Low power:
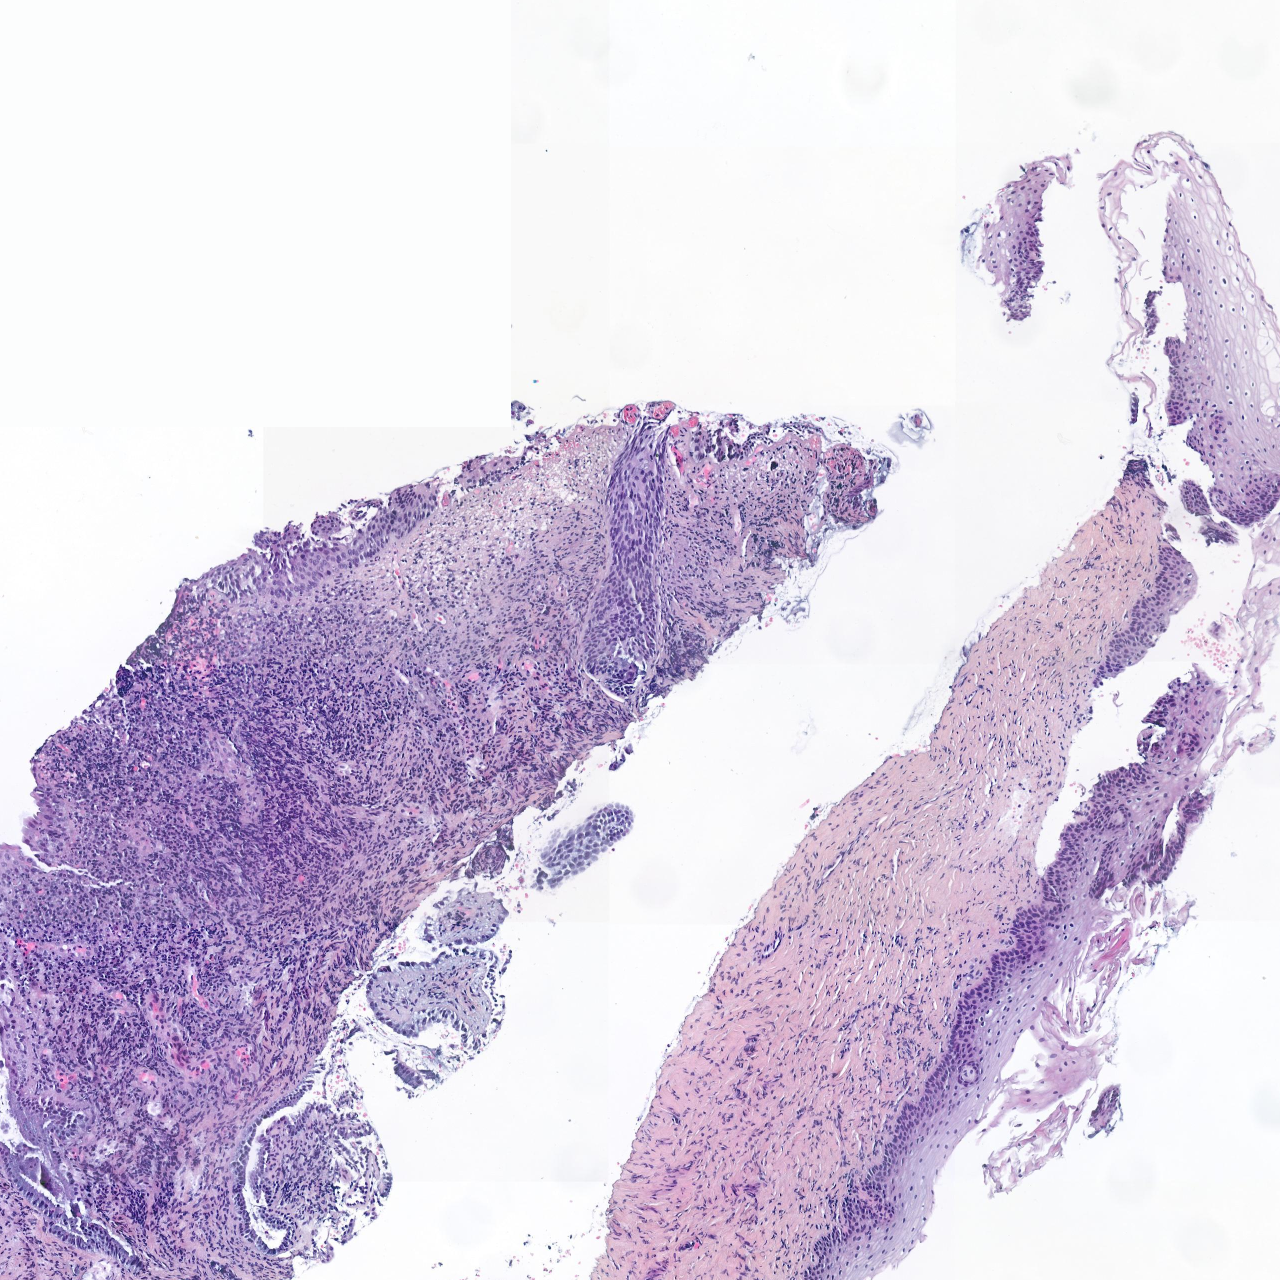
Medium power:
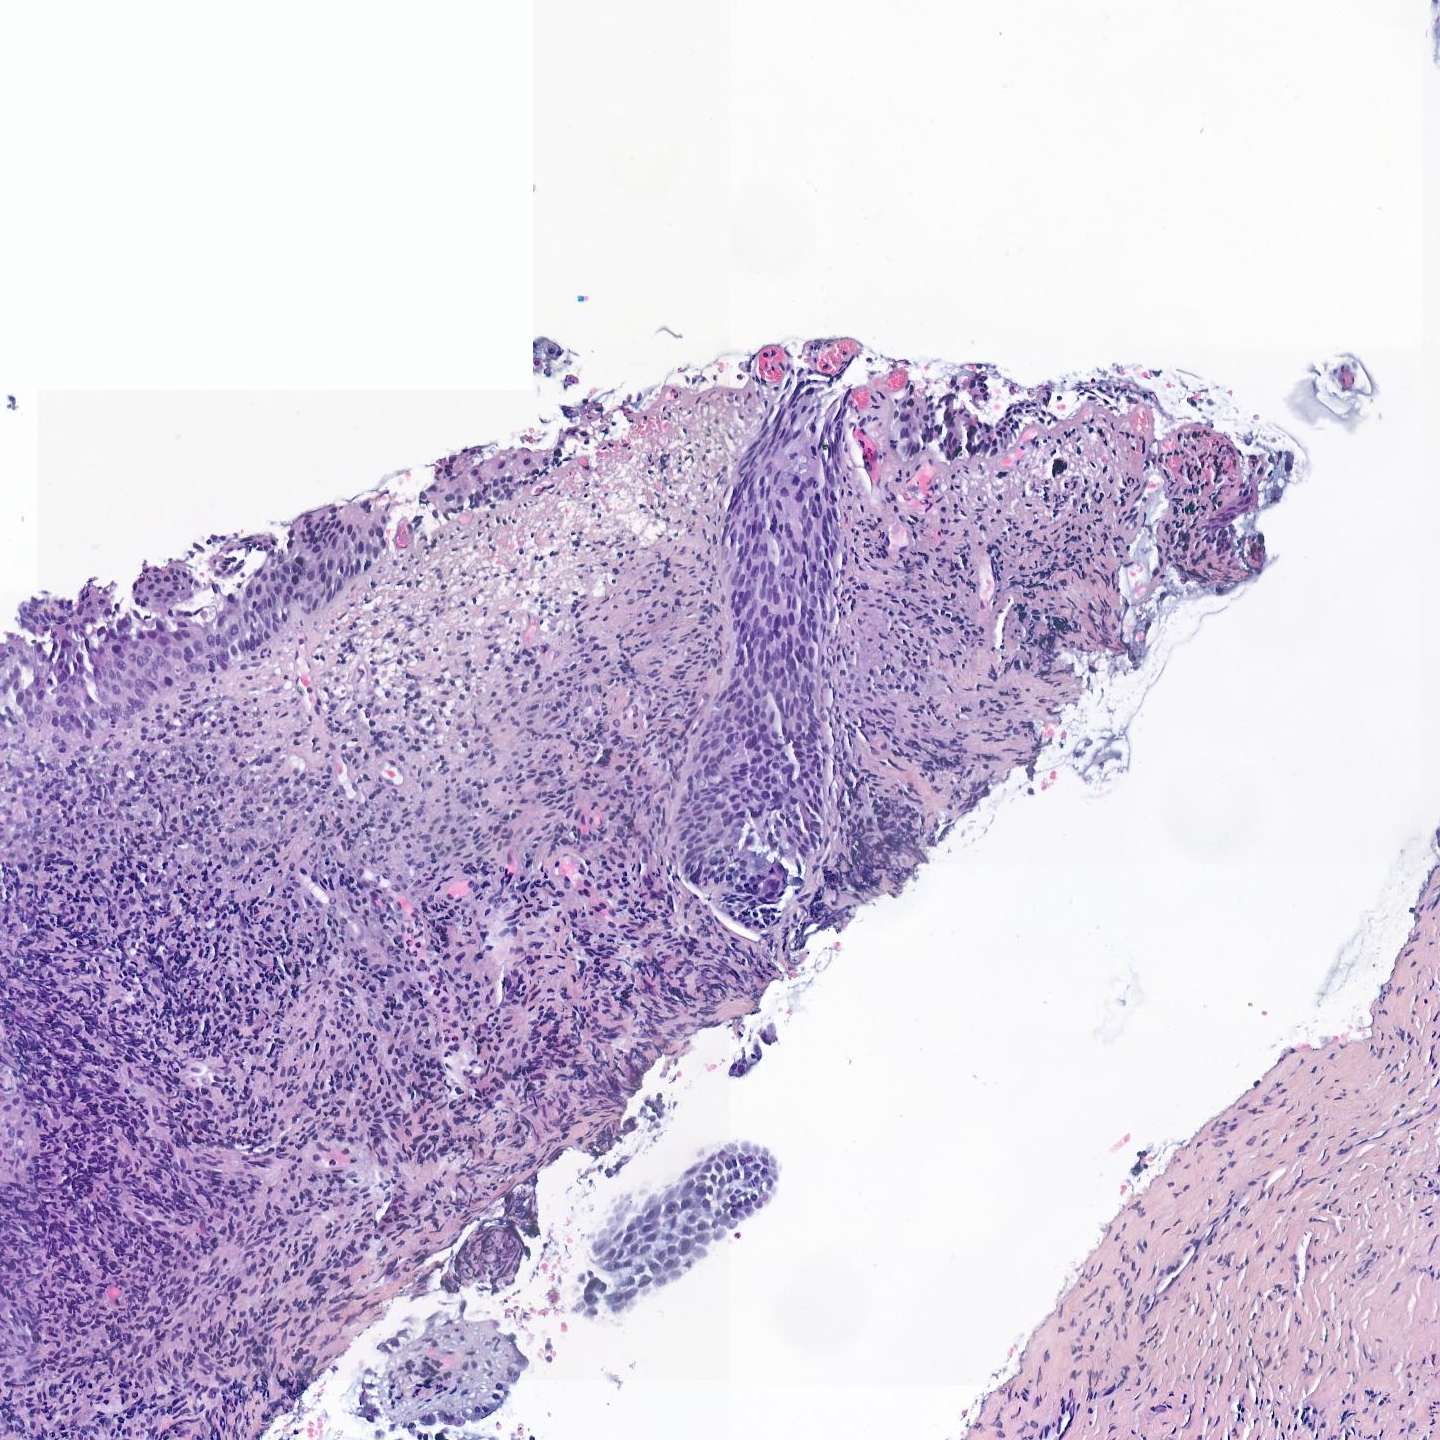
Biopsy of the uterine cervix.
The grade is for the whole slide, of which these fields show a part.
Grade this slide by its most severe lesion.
Most severe finding on the slide: high-grade squamous intraepithelial lesion.